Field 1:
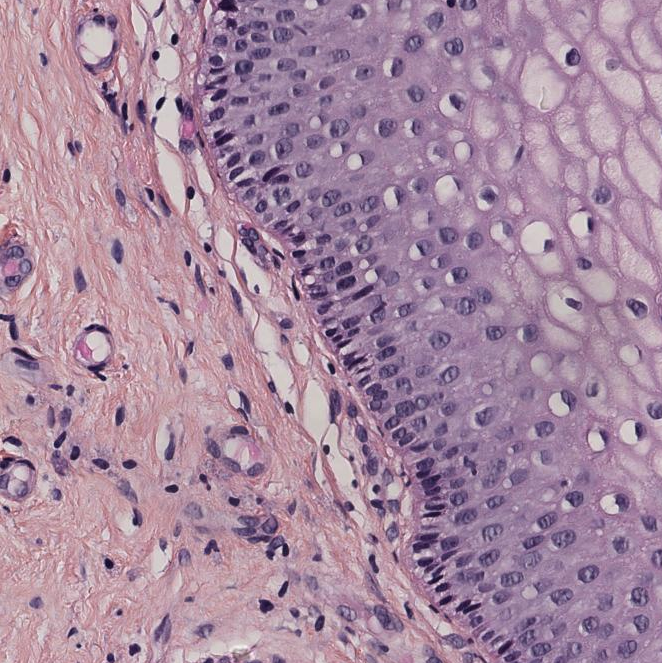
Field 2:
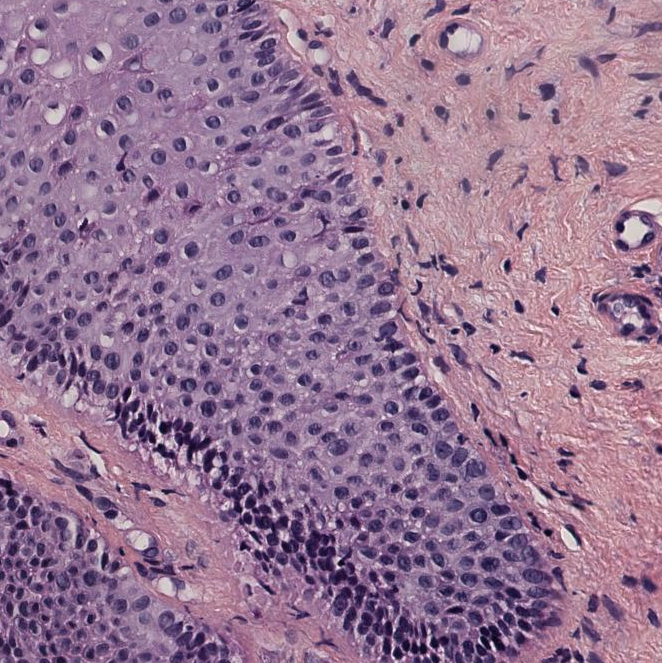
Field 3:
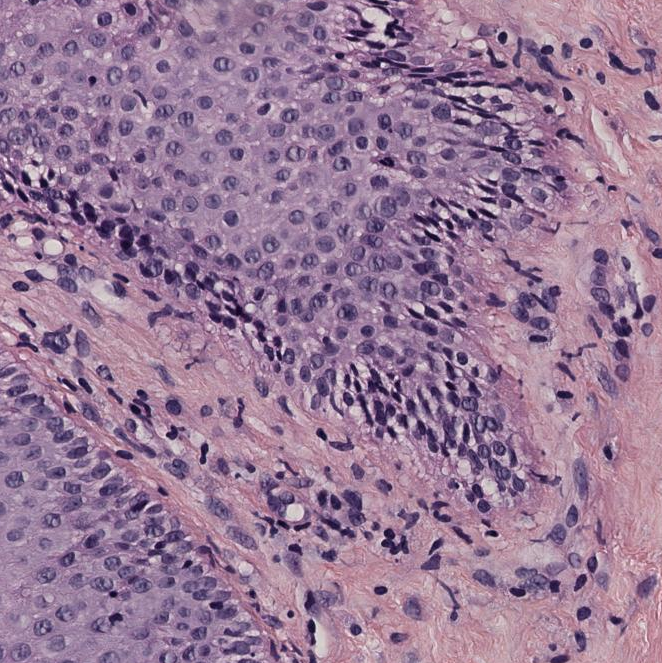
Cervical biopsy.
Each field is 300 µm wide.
Field 1: benign.
Field 2: benign.
Field 3: benign.